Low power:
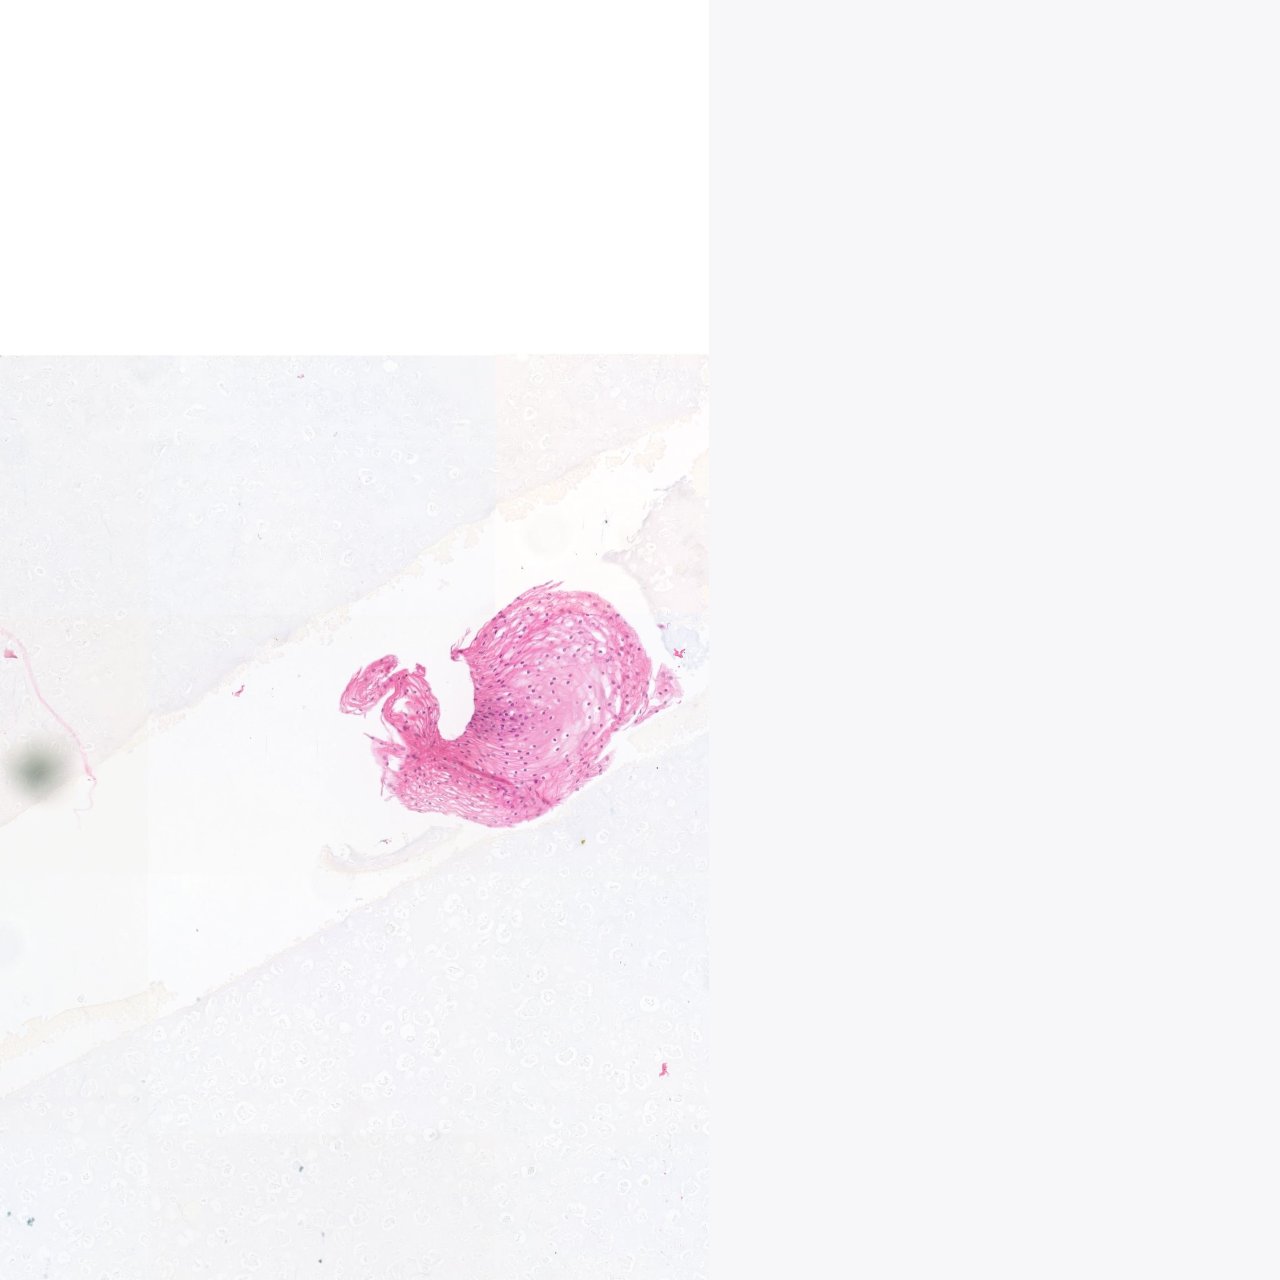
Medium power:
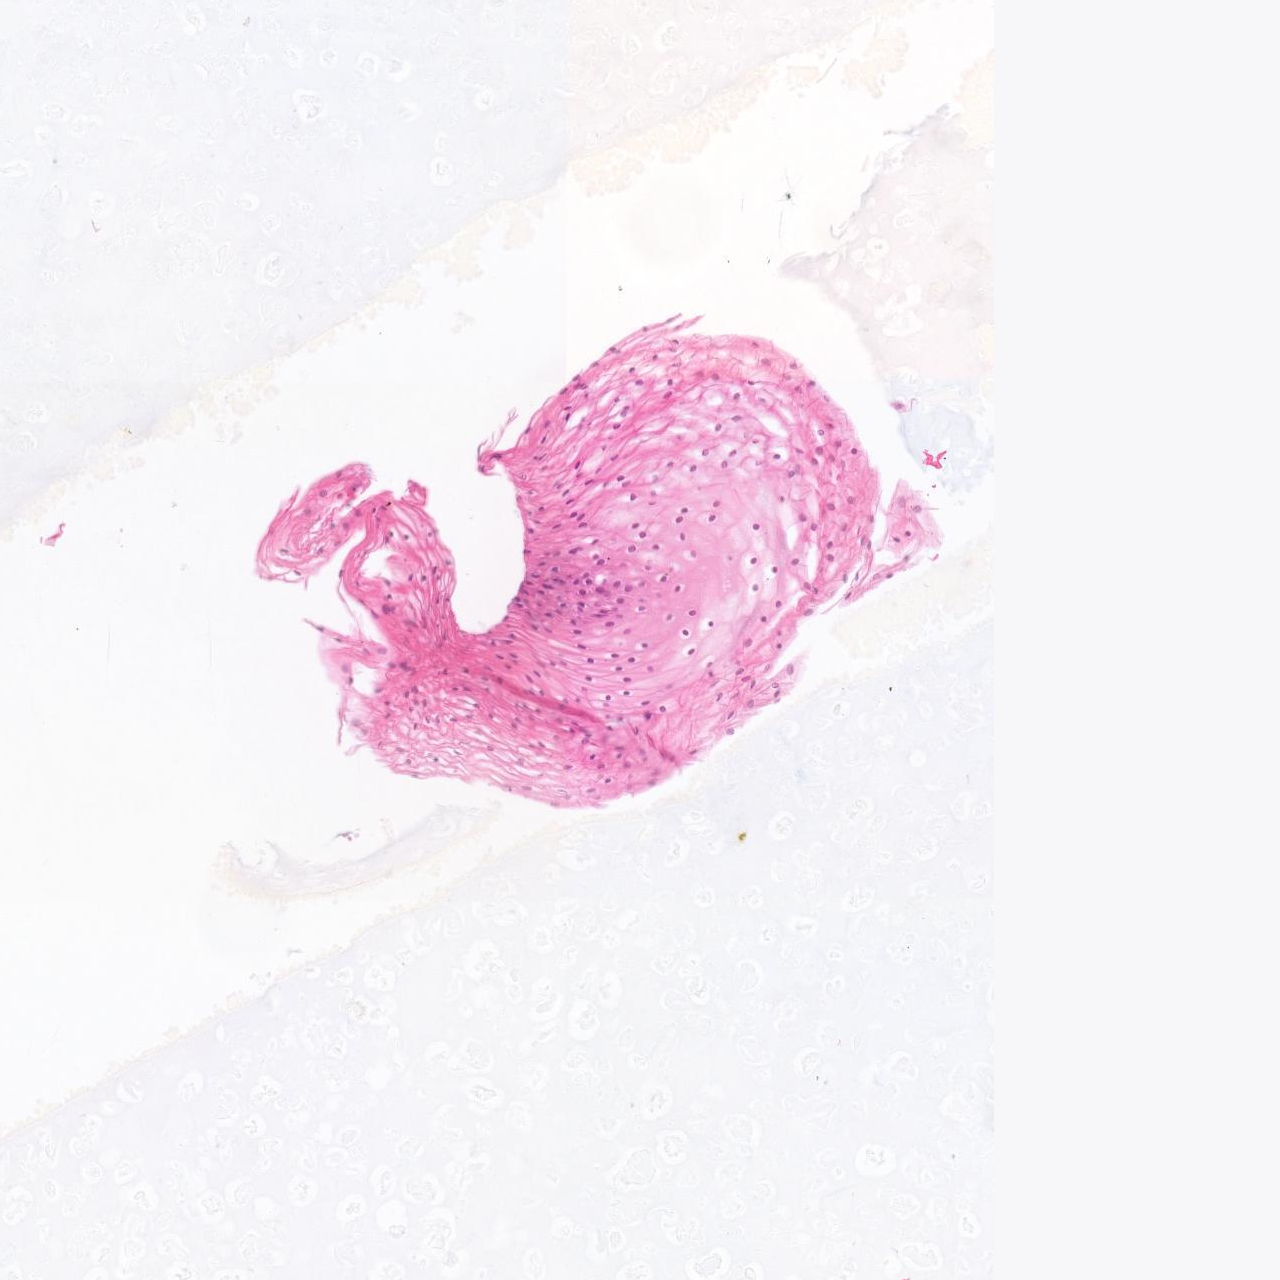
Cervical biopsy.
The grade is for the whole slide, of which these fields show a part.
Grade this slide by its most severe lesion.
Benign (normal or subnormal).